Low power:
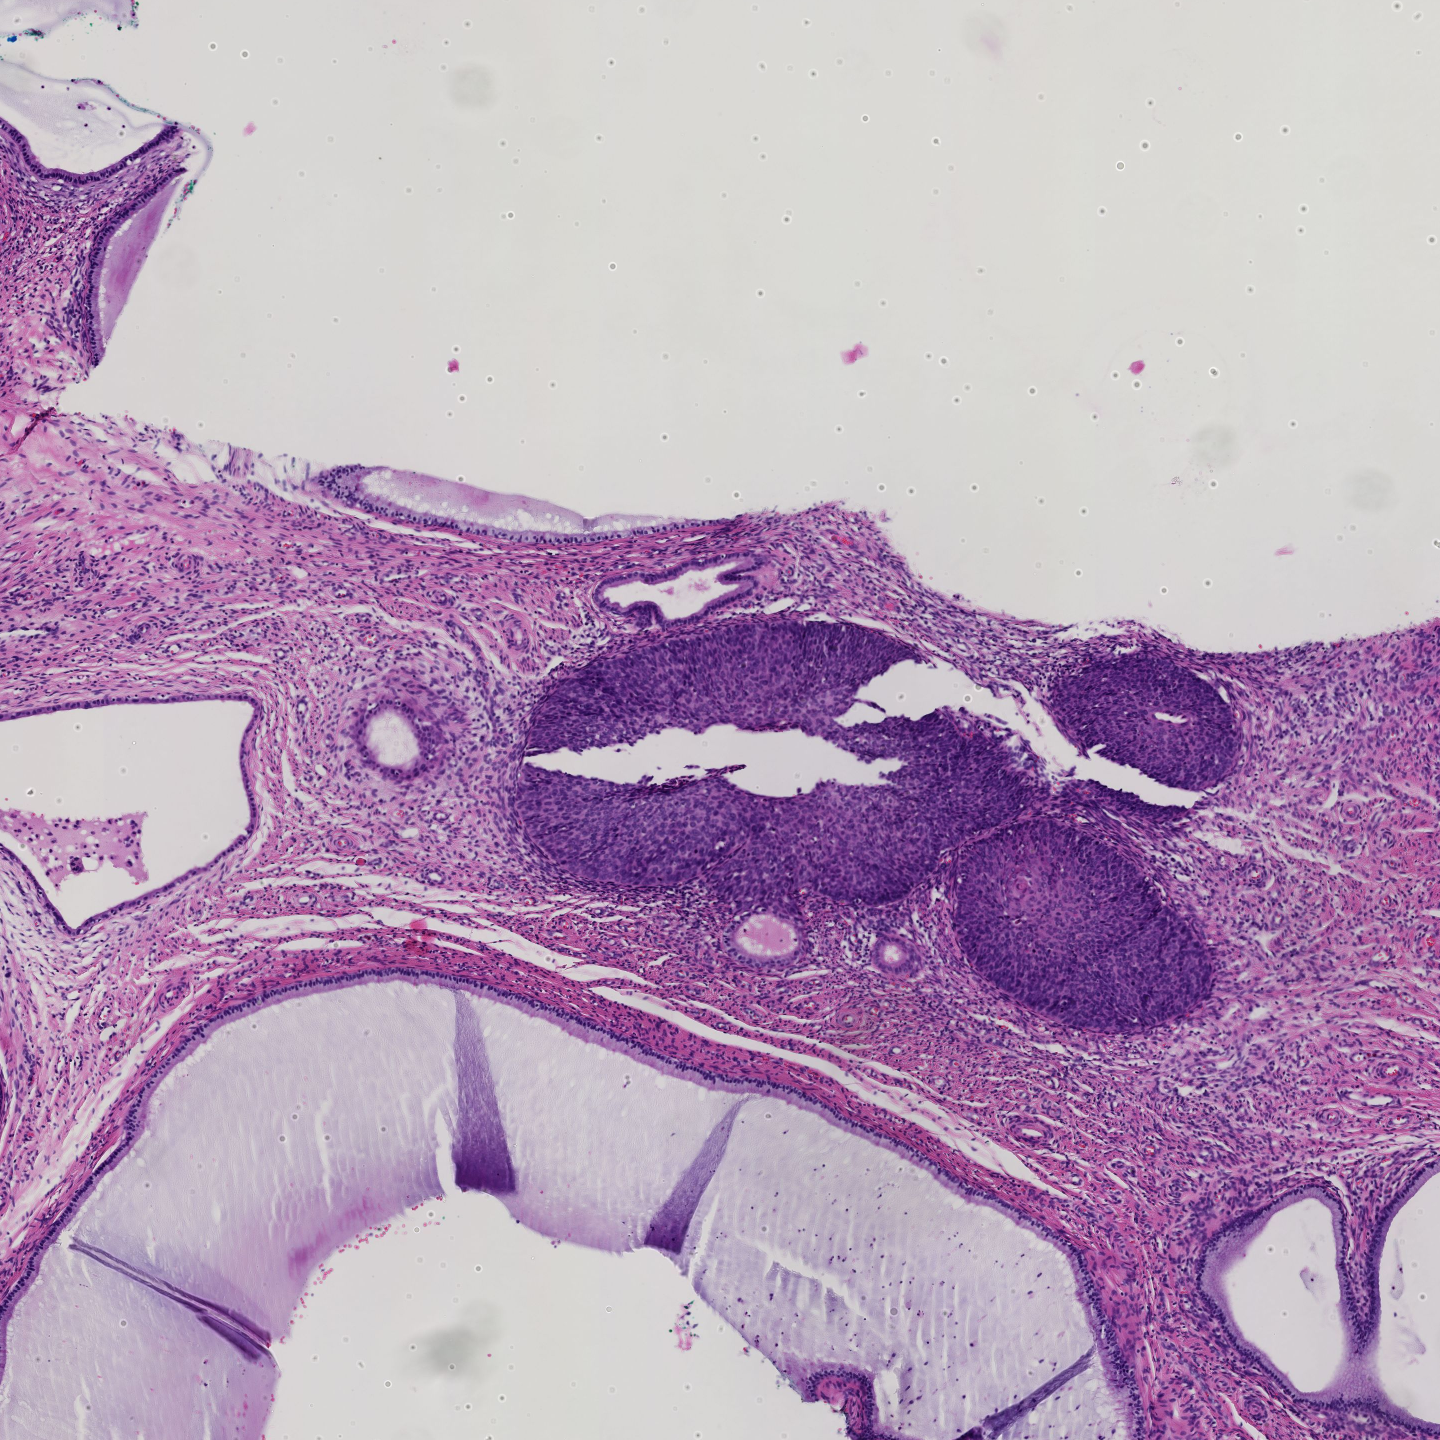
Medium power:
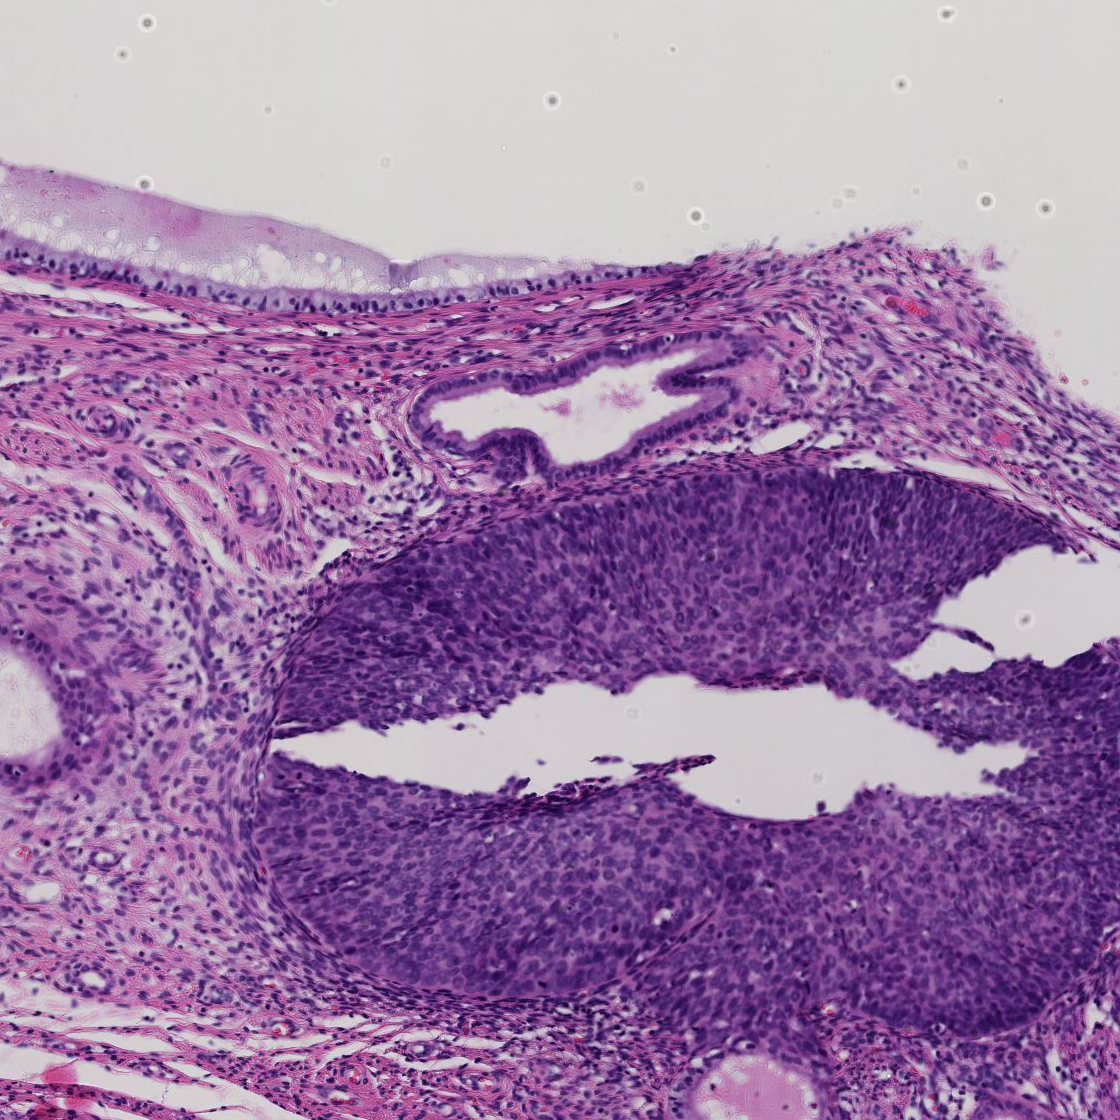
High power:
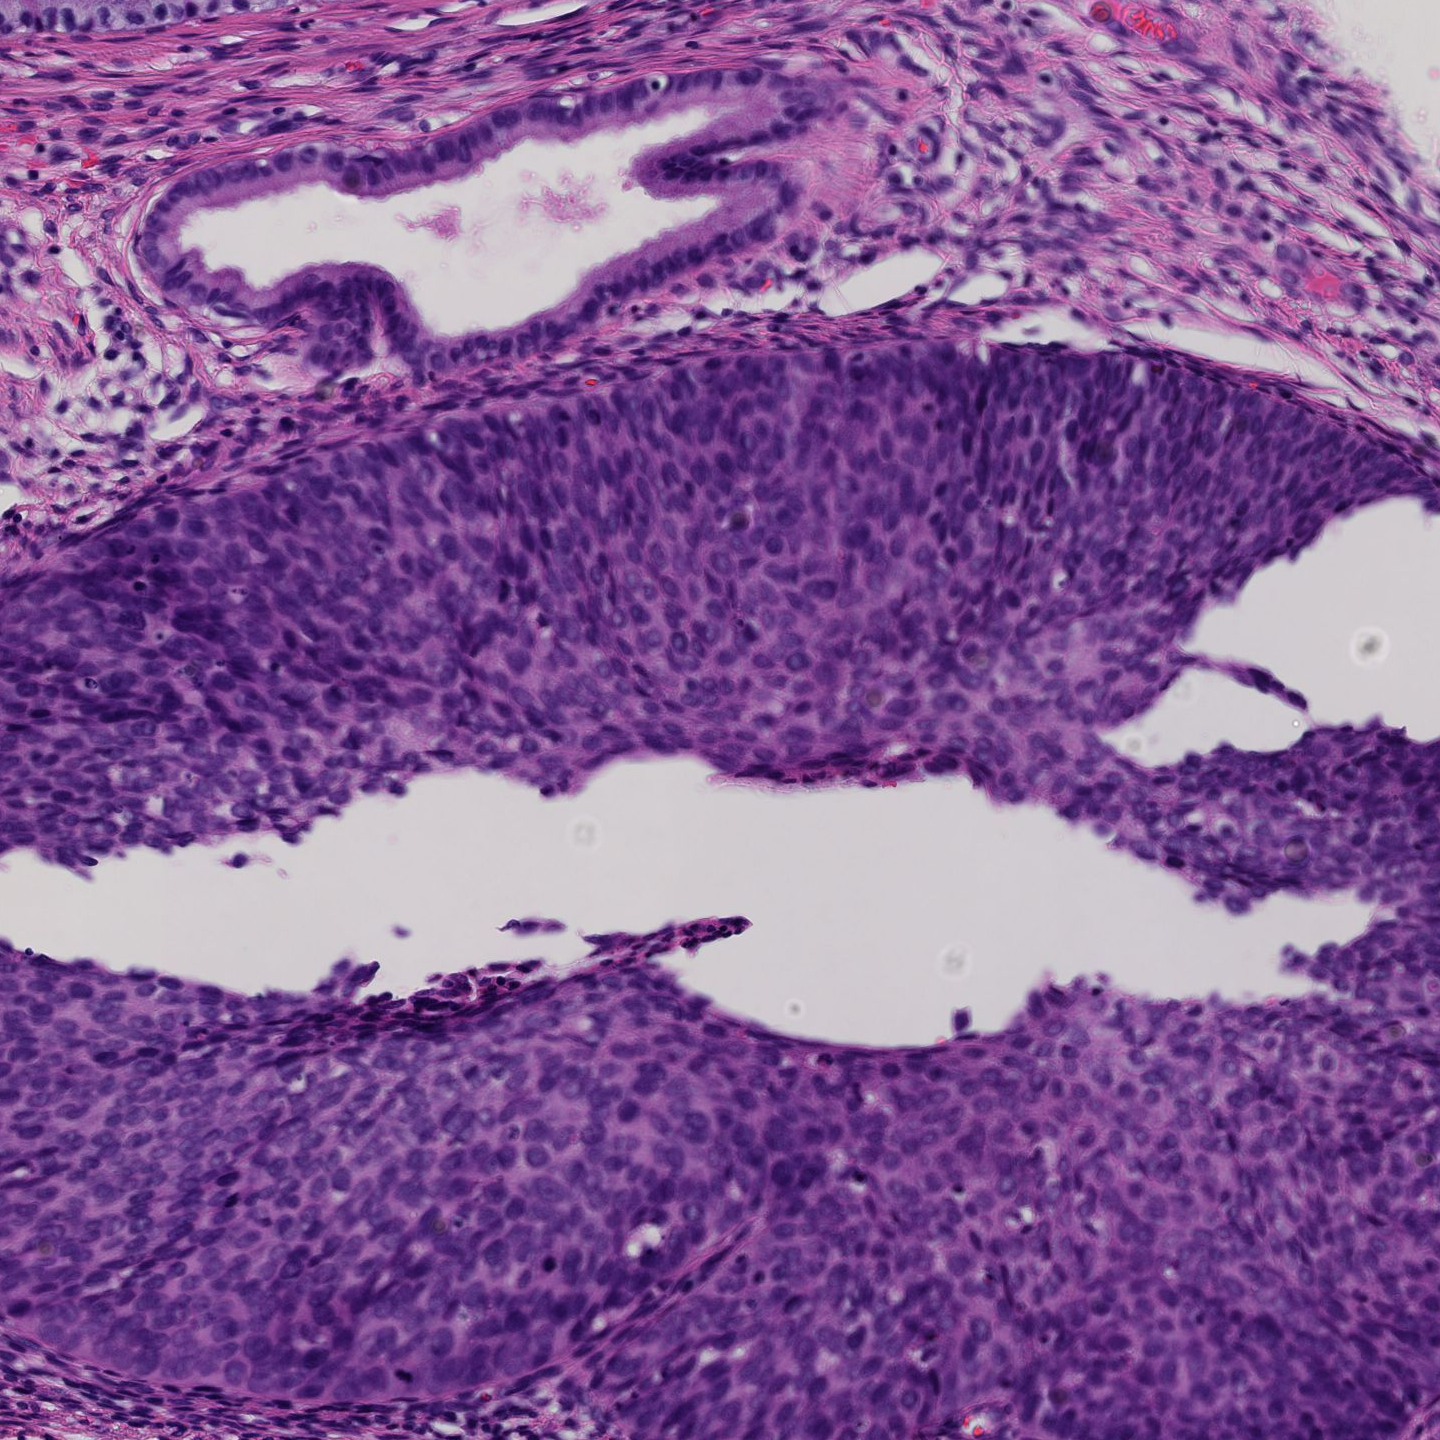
Cone excision of the uterine cervix.
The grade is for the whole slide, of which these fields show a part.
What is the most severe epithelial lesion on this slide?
Slide grade: HSIL (high-grade squamous intraepithelial lesion).